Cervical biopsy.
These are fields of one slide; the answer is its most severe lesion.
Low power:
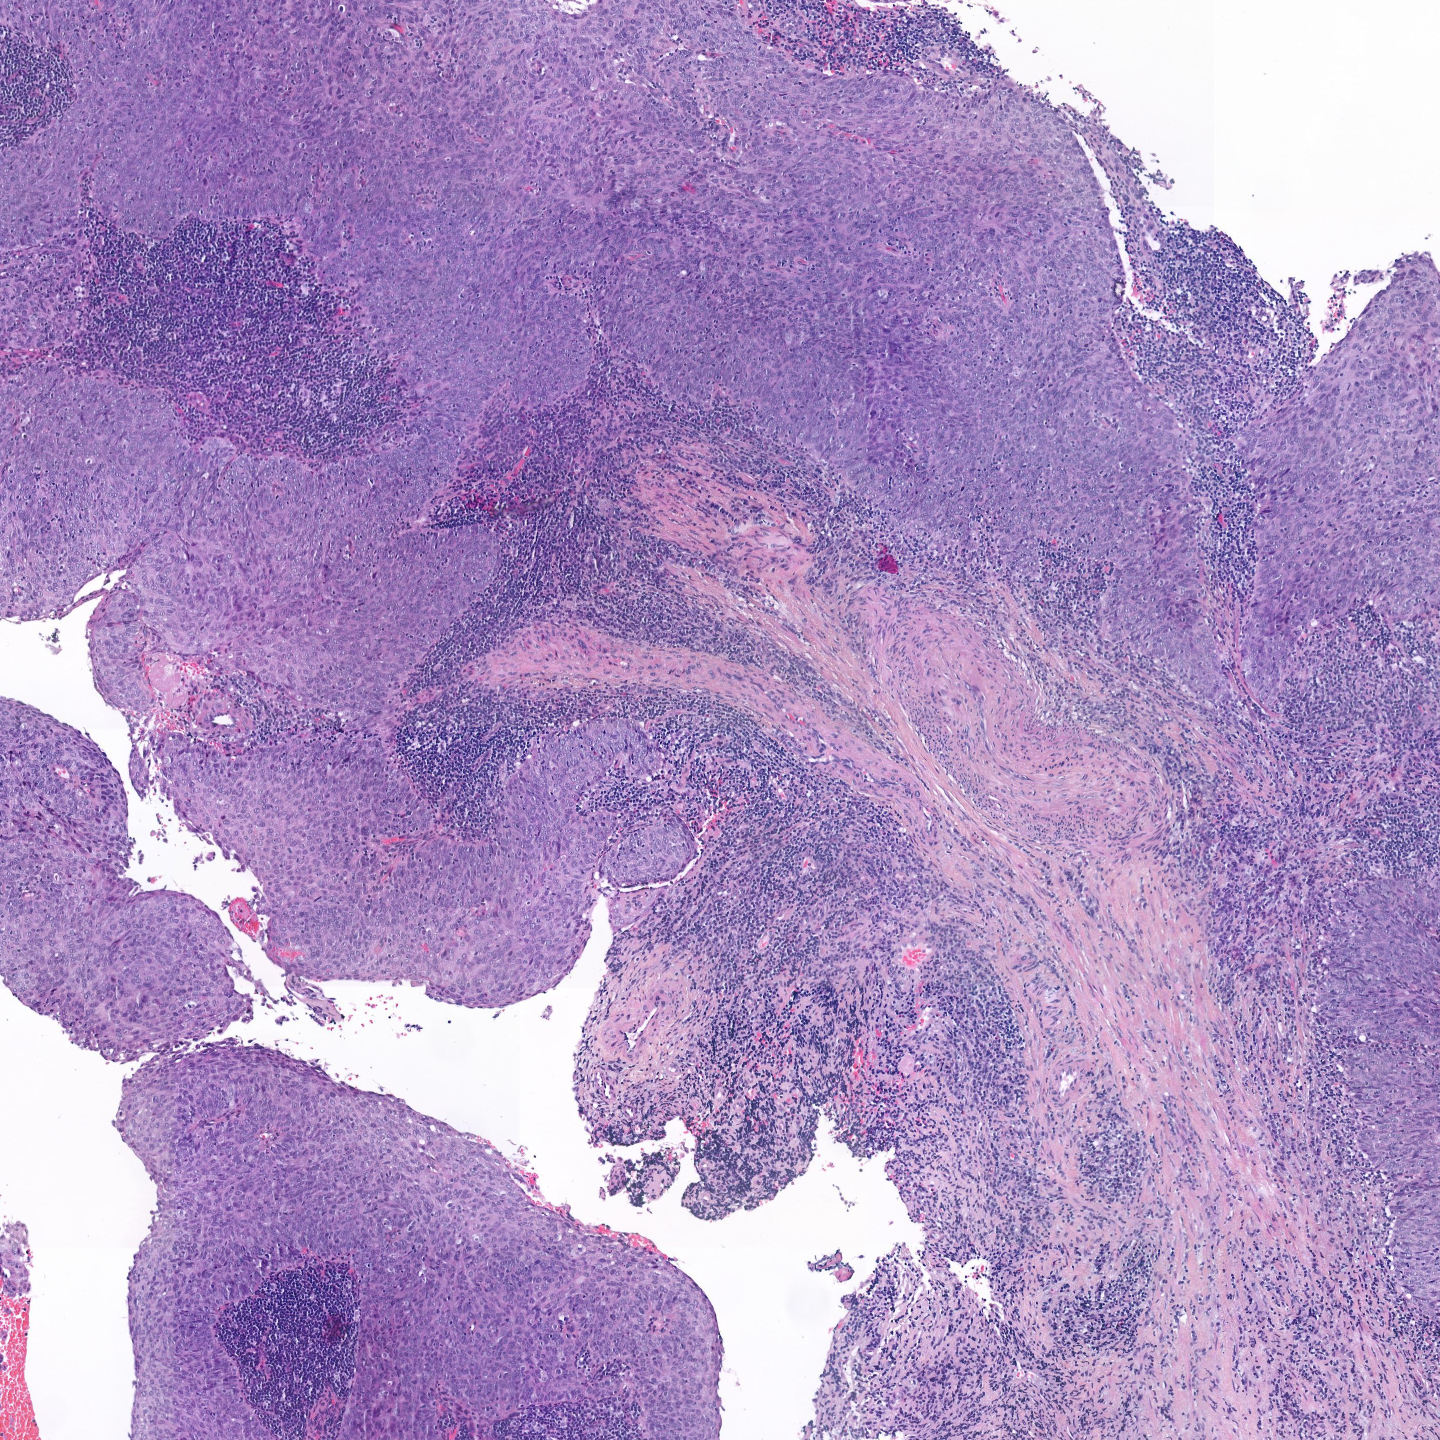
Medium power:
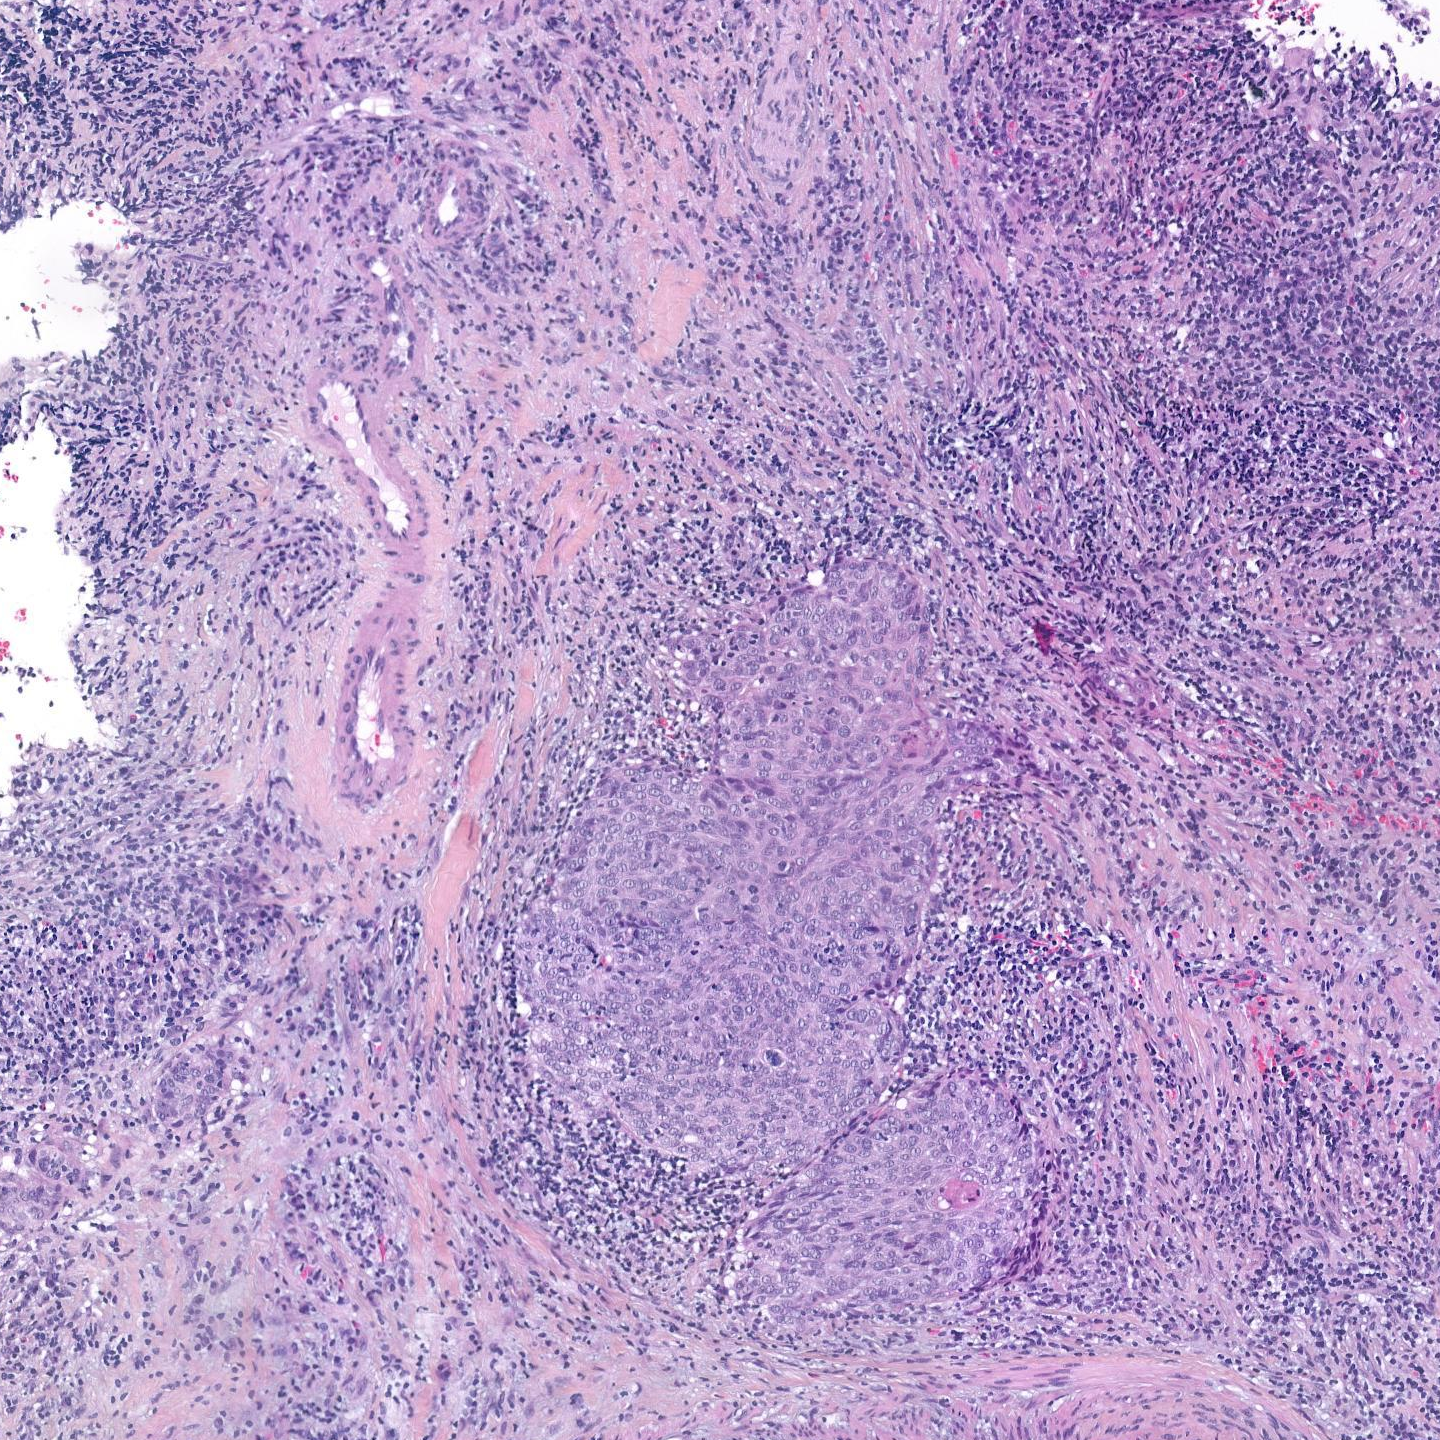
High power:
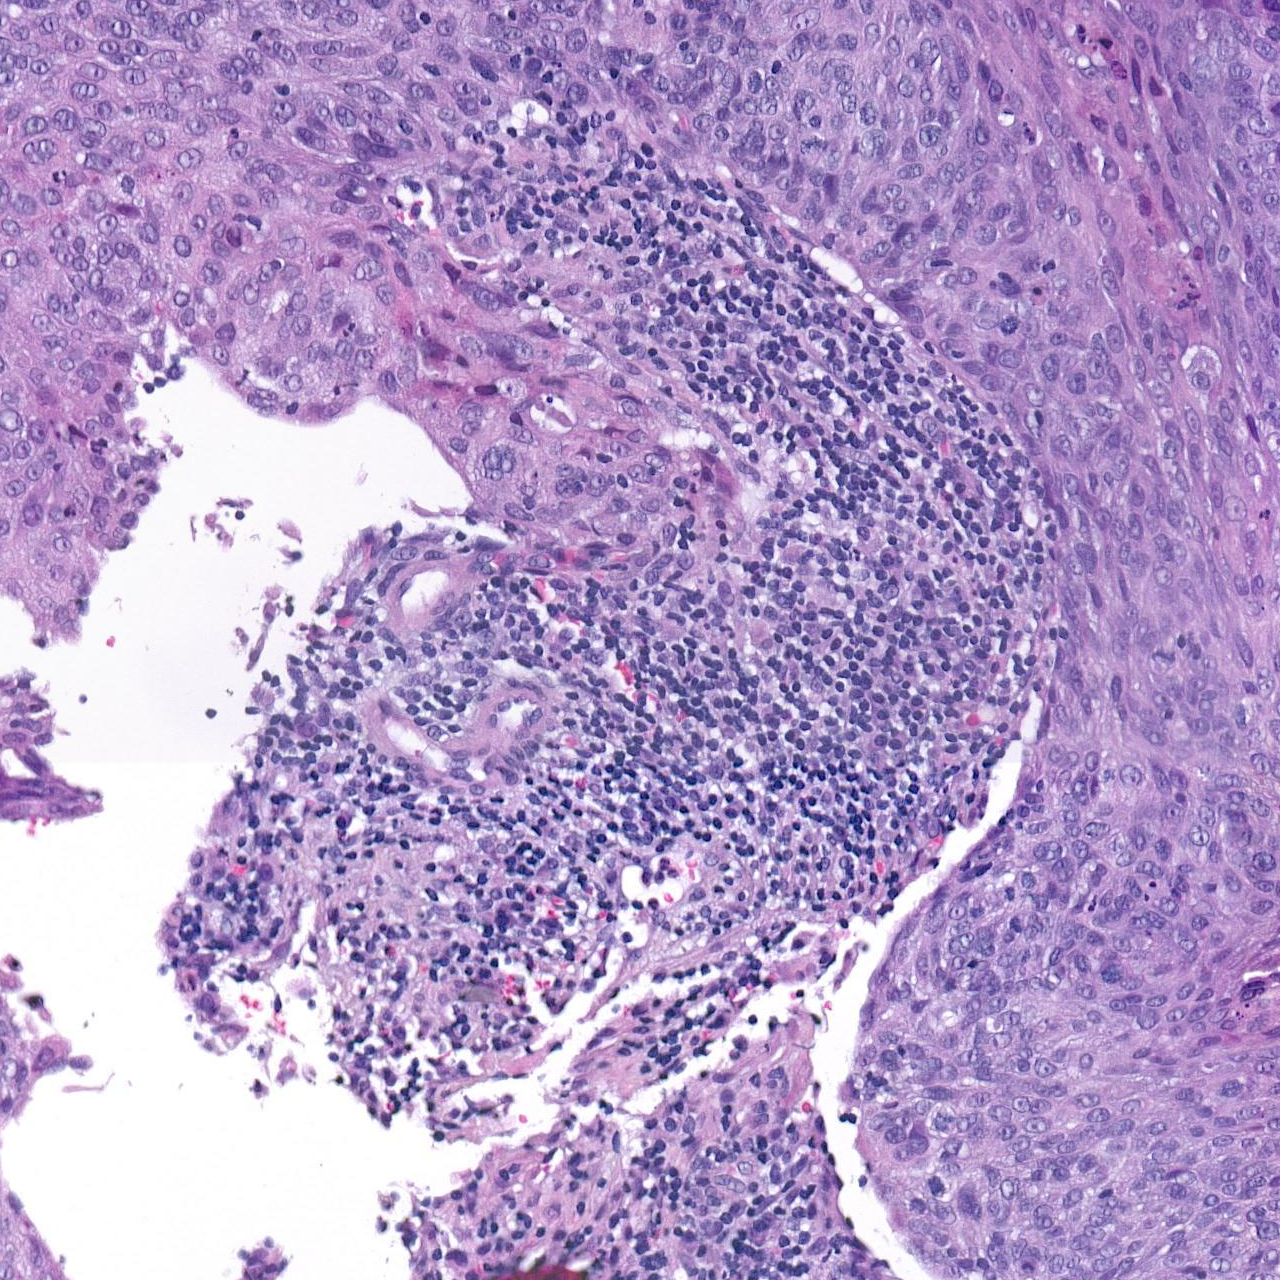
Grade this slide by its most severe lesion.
Slide grade: invasive cancer (squamous carcinoma).